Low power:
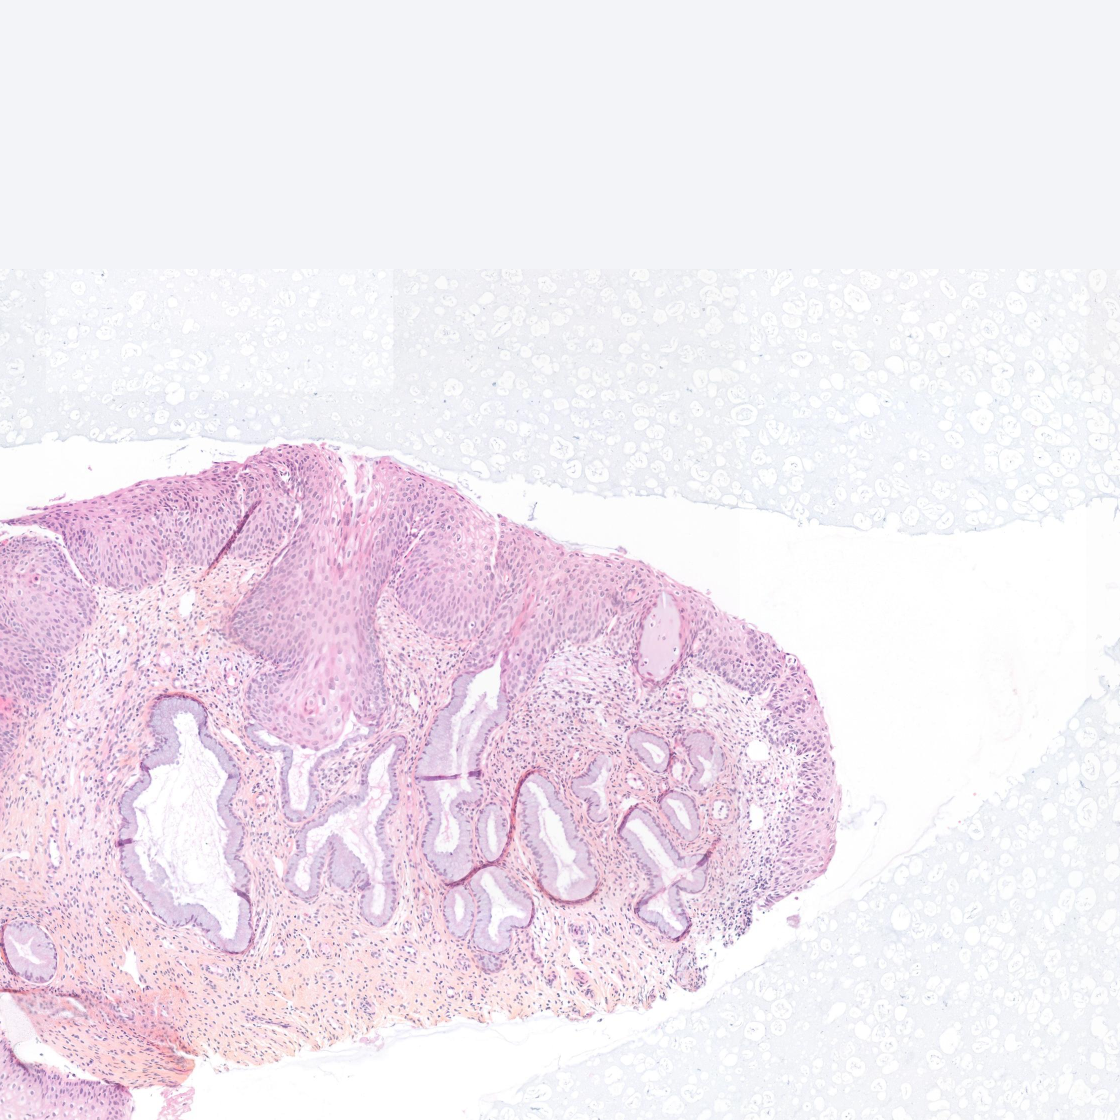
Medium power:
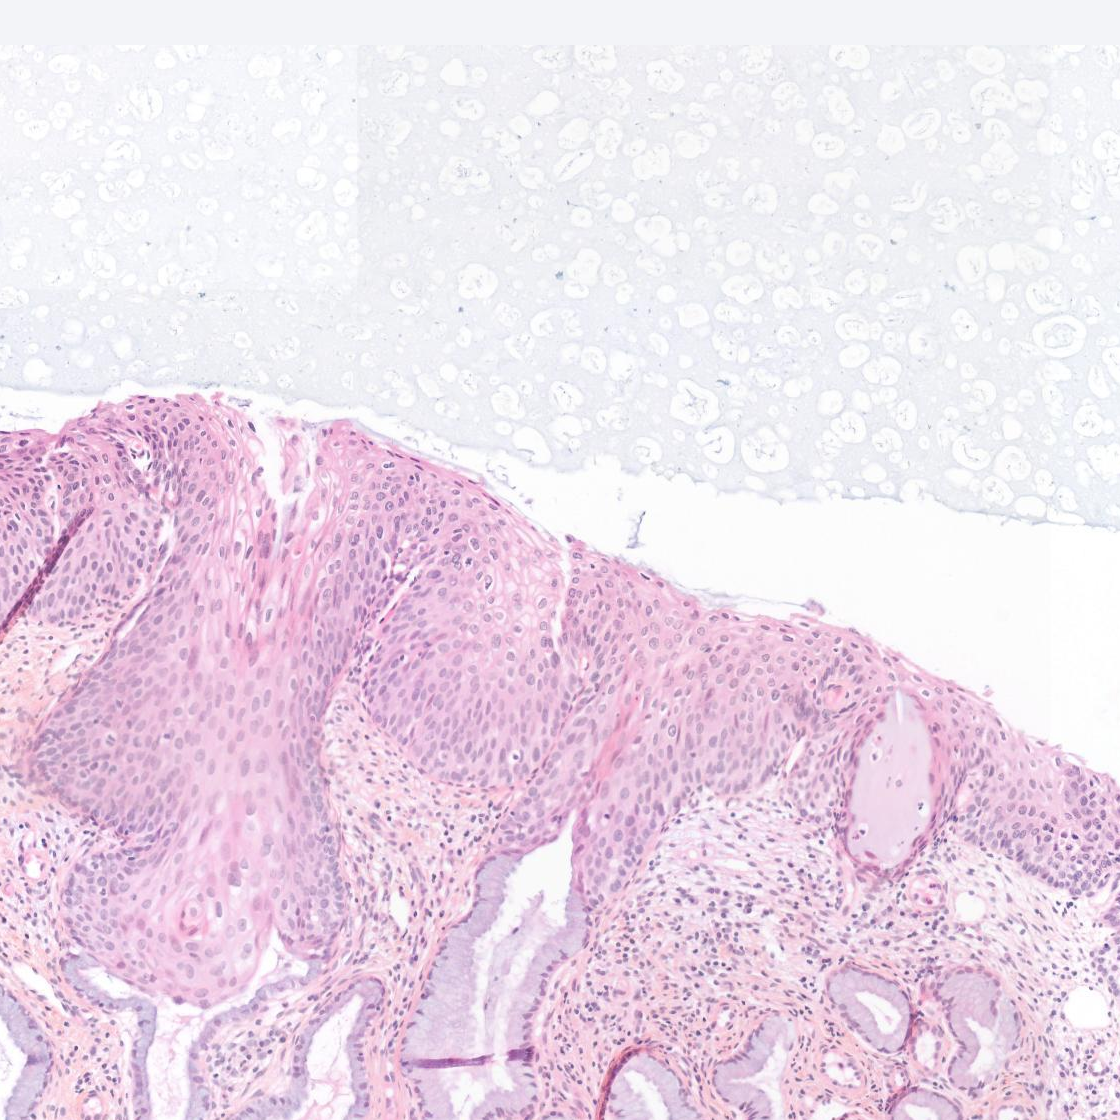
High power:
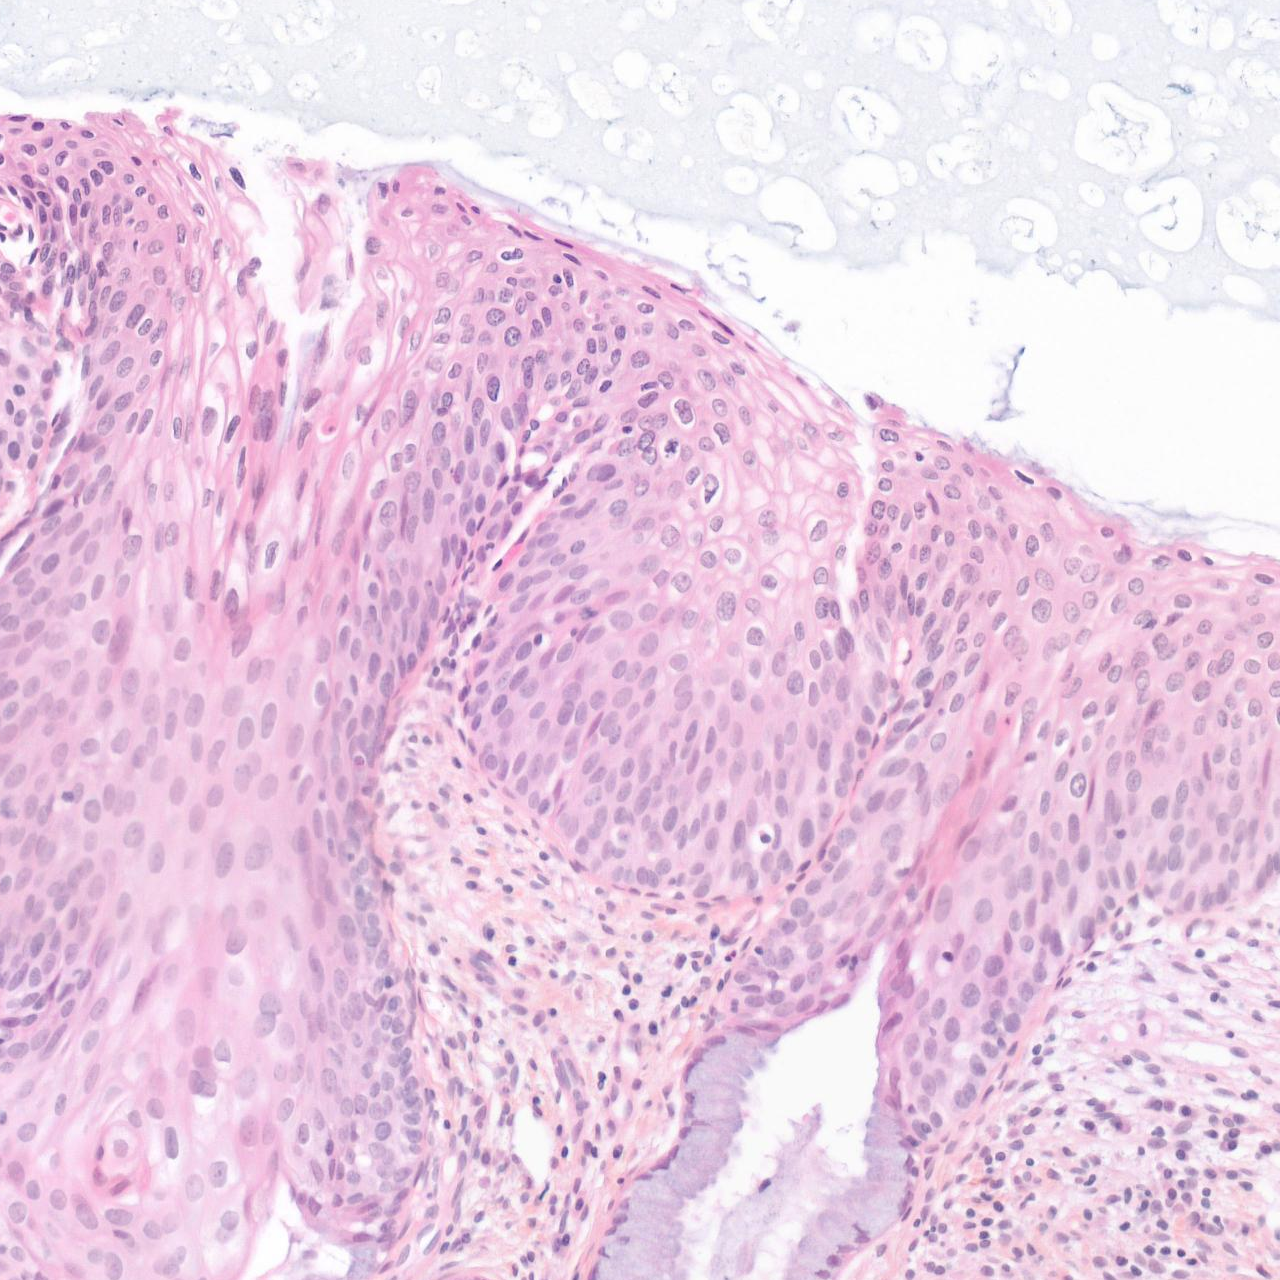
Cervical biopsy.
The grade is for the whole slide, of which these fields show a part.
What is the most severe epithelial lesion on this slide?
Slide grade: LSIL (low-grade squamous intraepithelial lesion).